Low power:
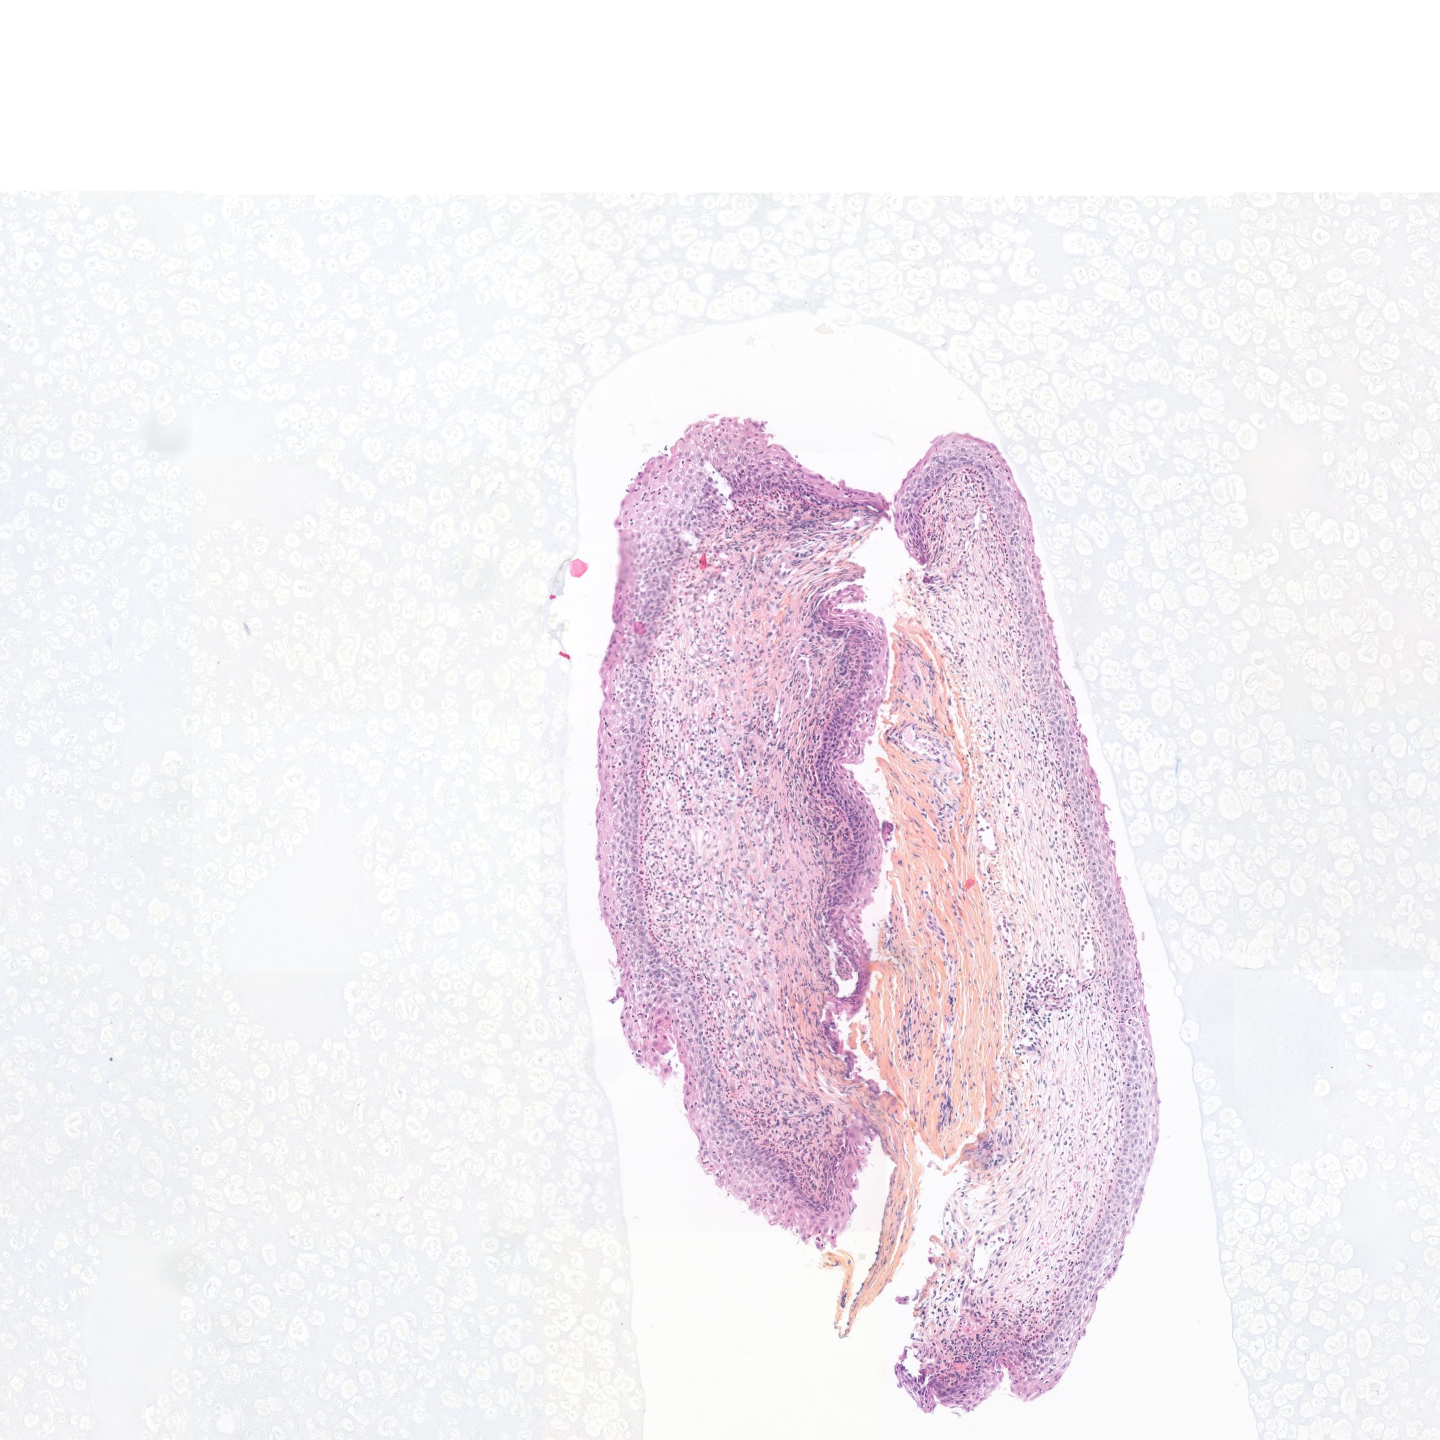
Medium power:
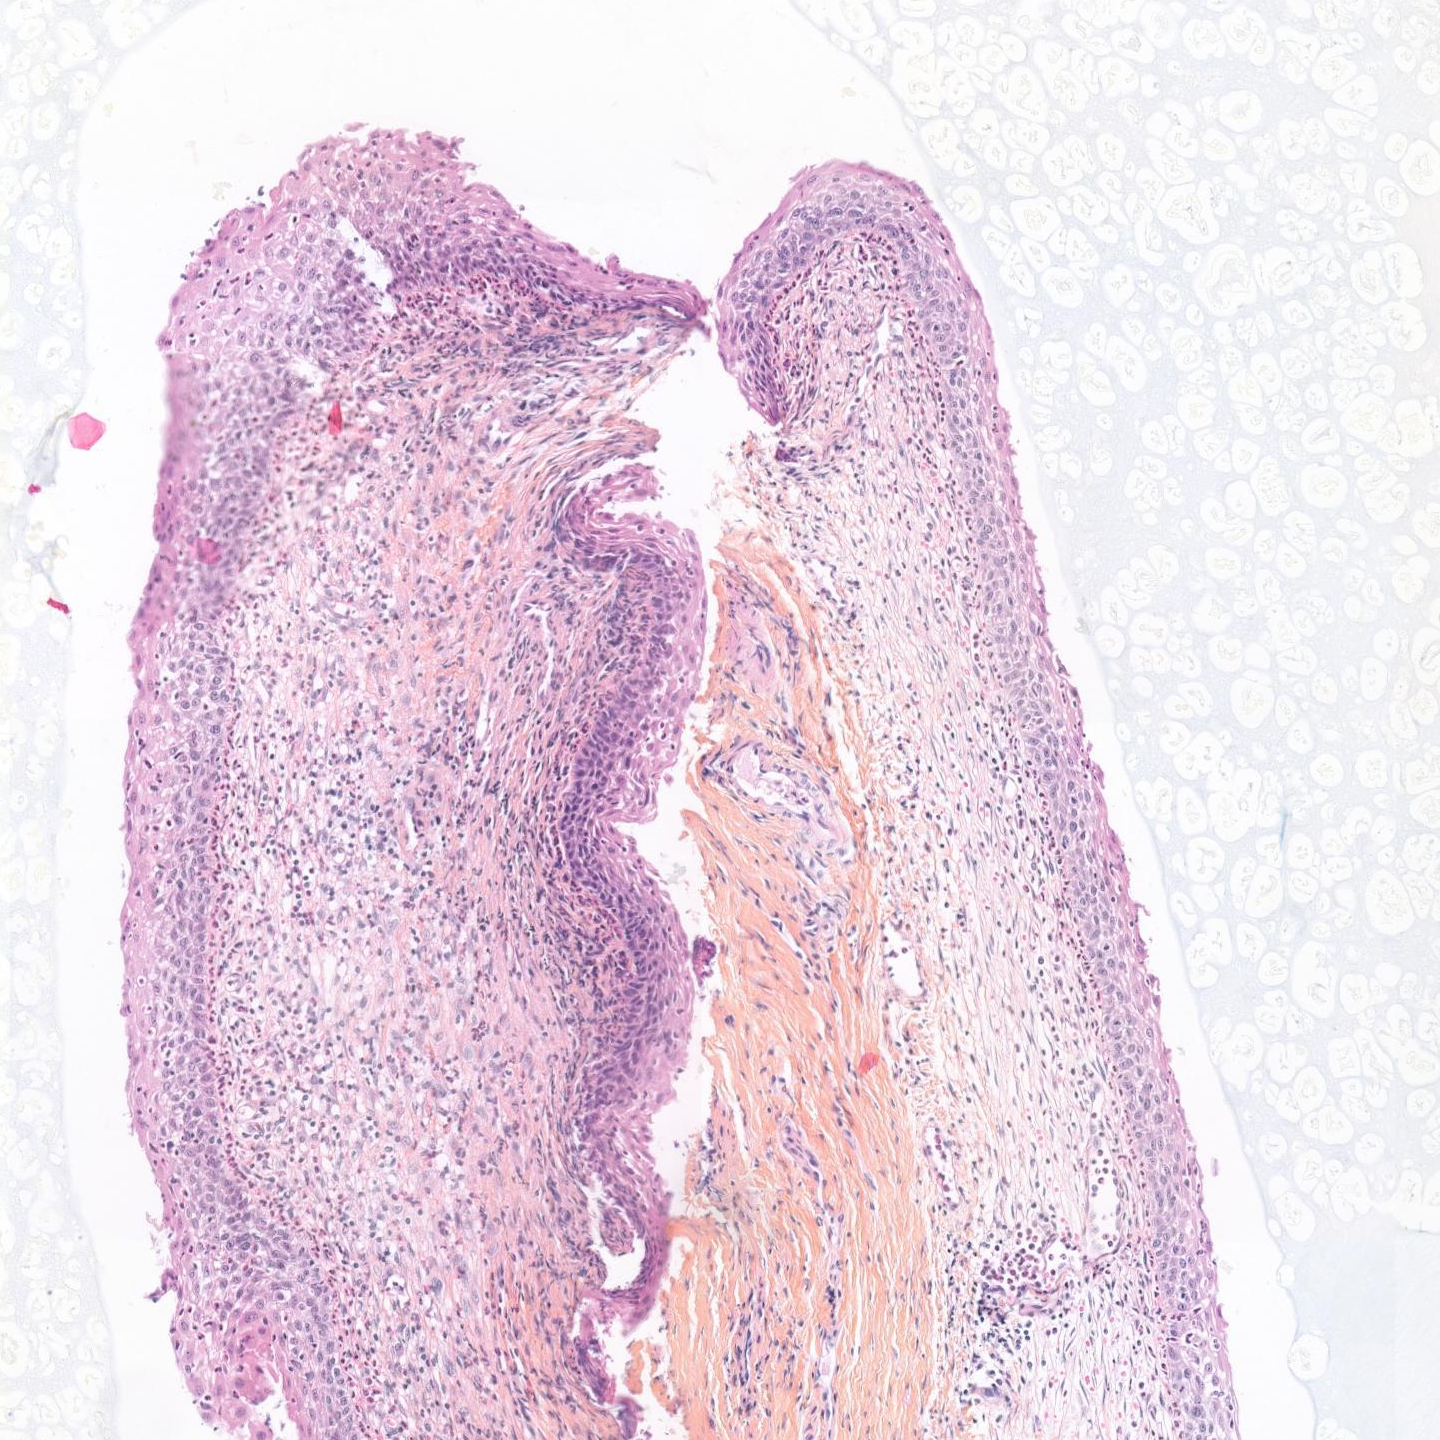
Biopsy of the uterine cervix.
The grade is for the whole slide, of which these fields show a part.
Slide grade: HSIL (high-grade squamous intraepithelial lesion).